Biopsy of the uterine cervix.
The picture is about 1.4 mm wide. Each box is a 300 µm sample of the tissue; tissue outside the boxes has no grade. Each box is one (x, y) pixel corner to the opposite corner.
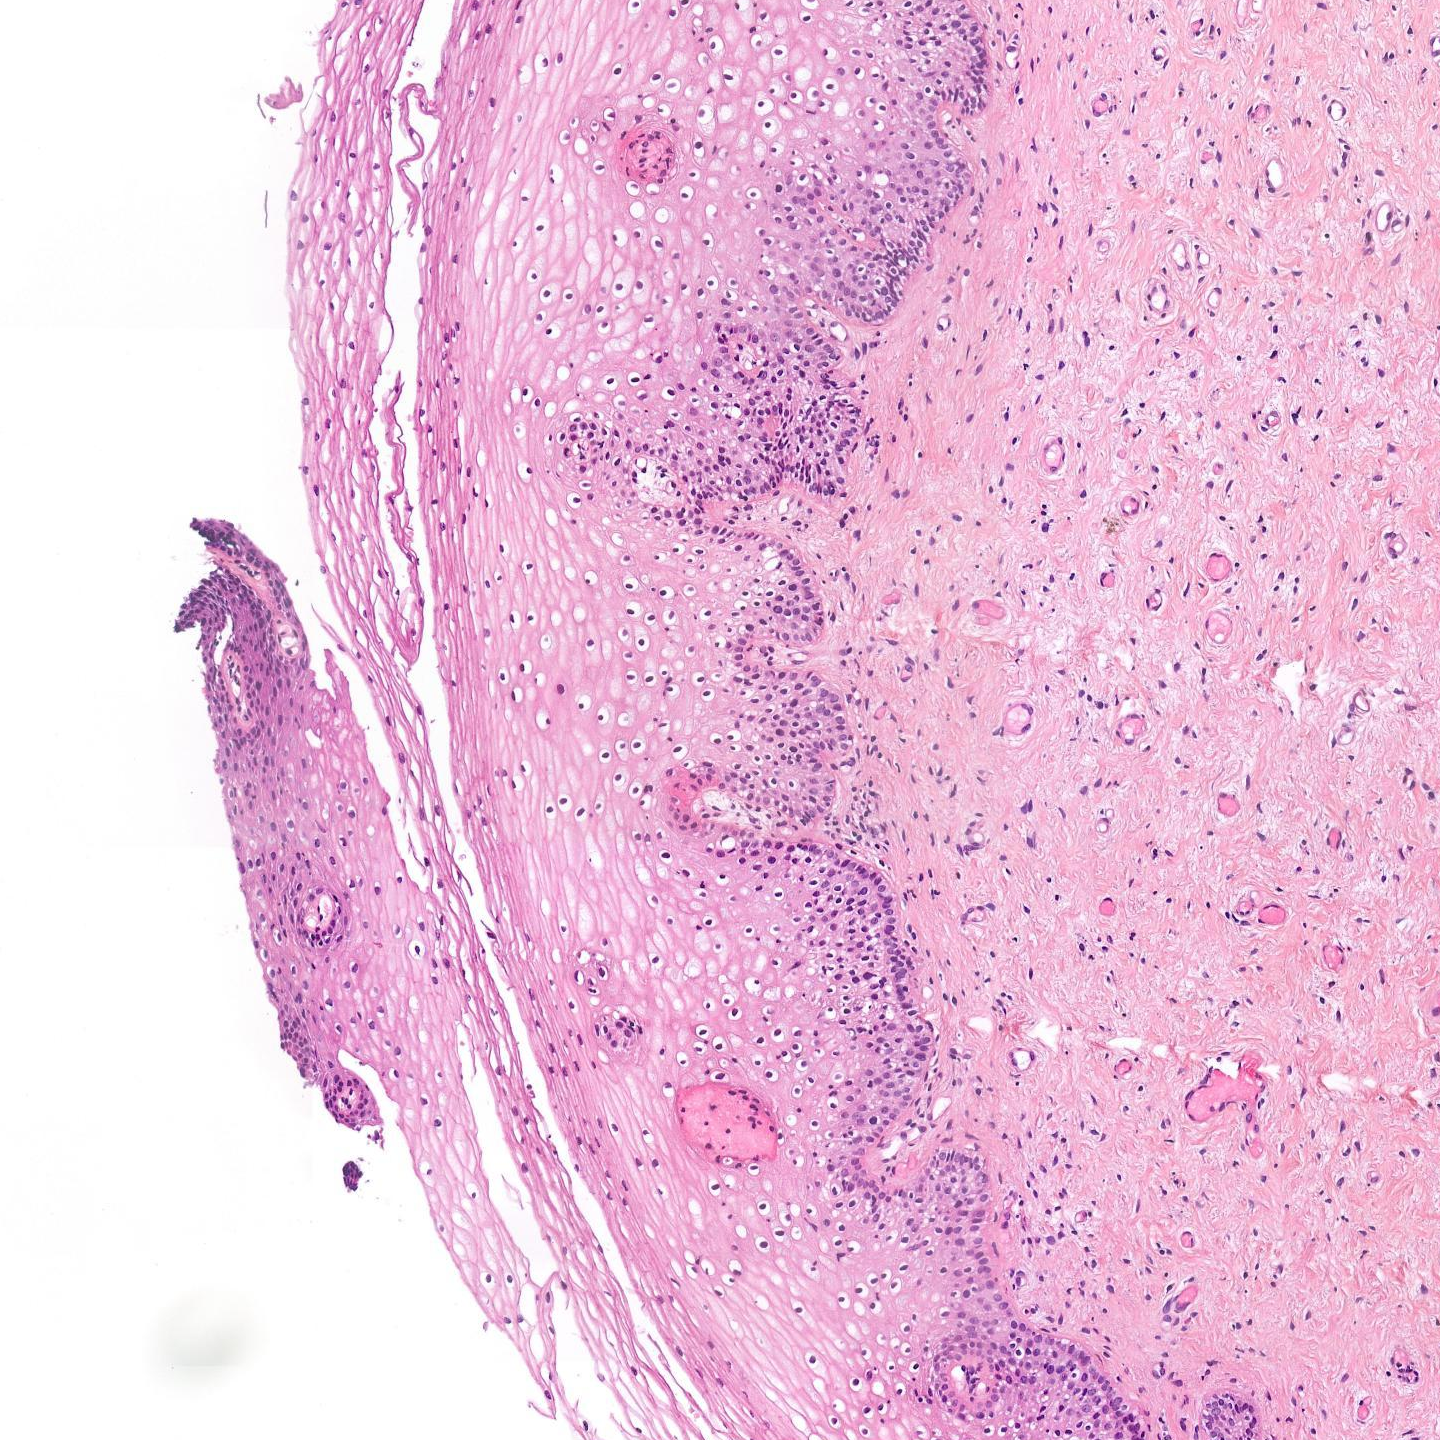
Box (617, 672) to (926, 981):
Benign.
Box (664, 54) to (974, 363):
Benign.
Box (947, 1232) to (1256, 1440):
Benign.